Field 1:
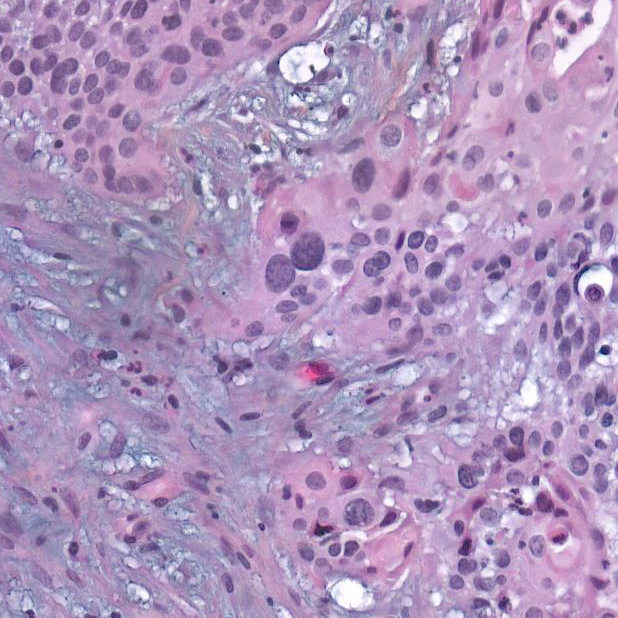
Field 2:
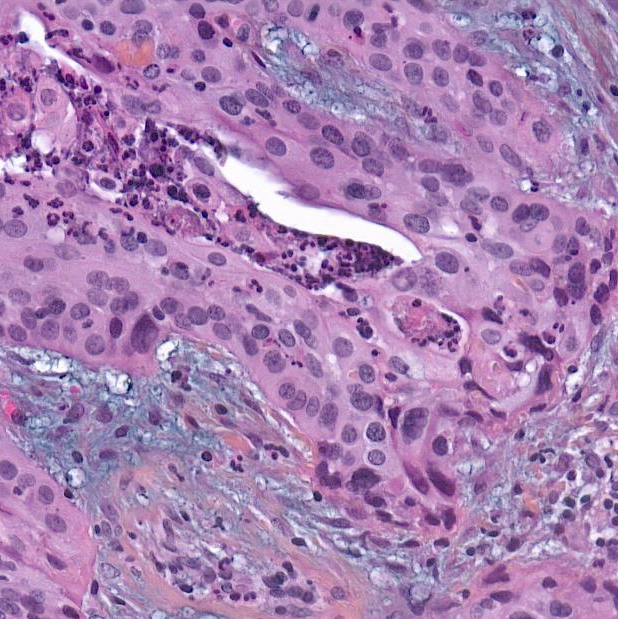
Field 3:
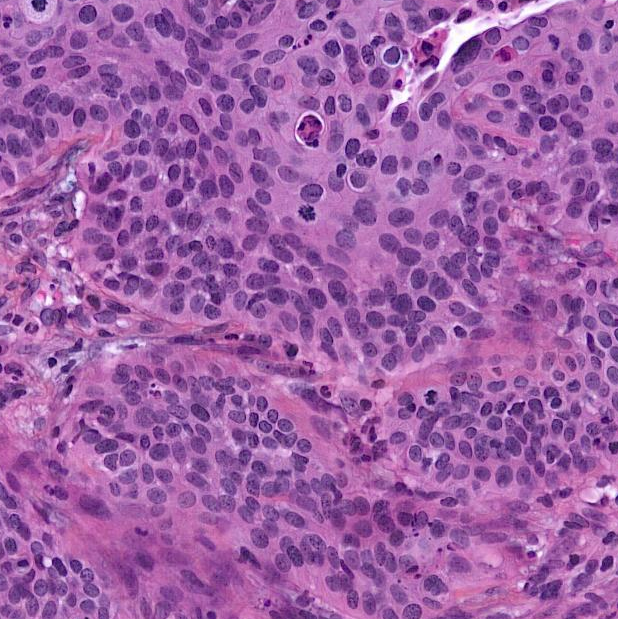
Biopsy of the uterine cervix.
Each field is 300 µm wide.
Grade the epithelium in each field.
Field 1: invasive cancer (squamous carcinoma).
Field 2: invasive cancer (squamous carcinoma).
Field 3: invasive cancer (squamous carcinoma).